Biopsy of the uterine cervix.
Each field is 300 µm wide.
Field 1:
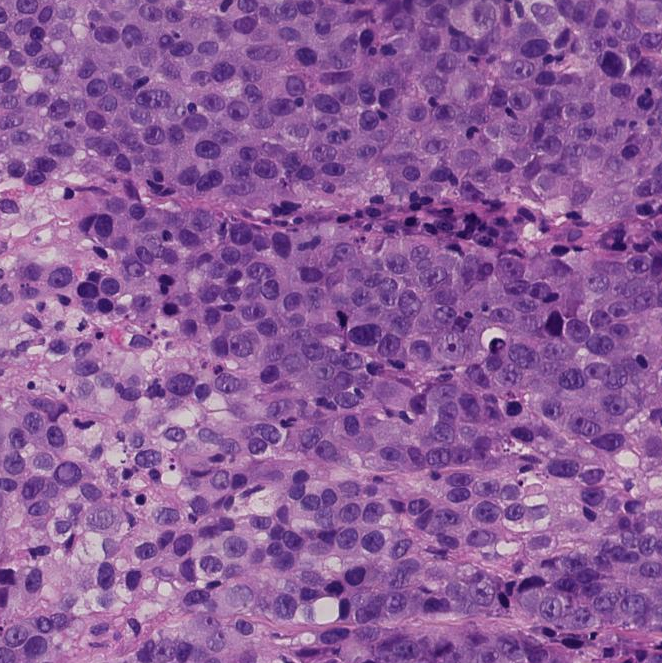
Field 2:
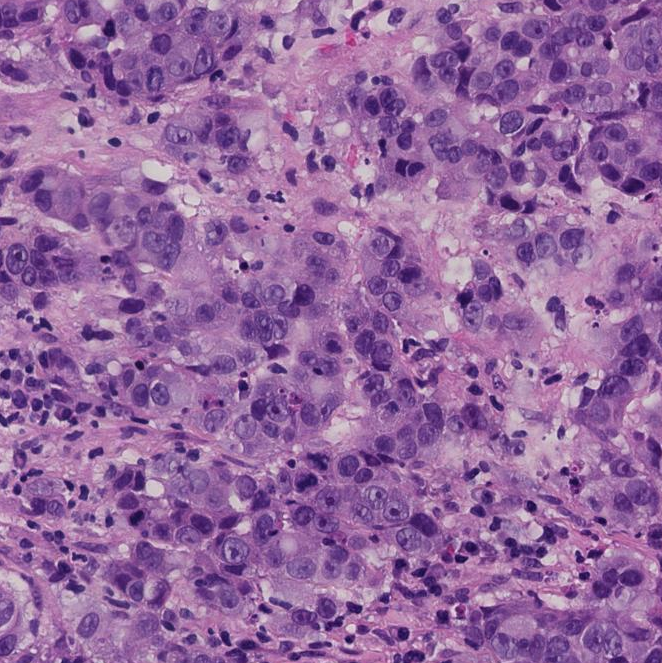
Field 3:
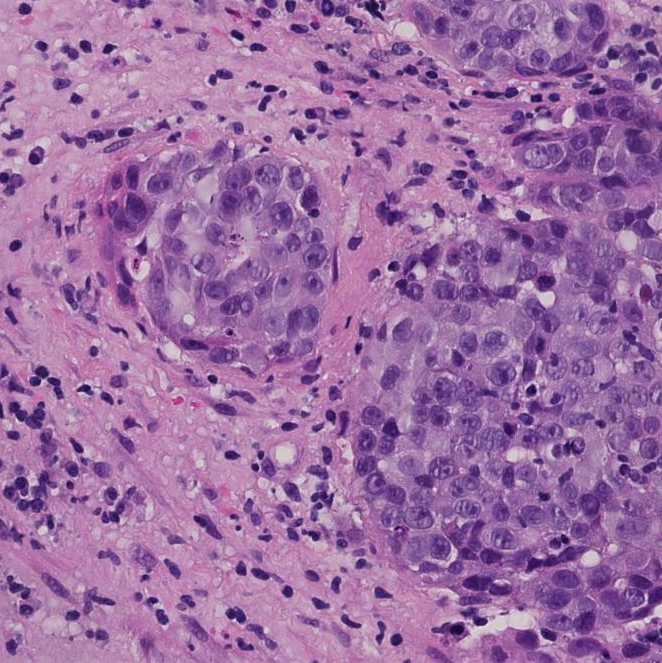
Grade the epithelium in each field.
Field 1: invasive squamous carcinoma.
Field 2: invasive squamous carcinoma.
Field 3: invasive squamous carcinoma.